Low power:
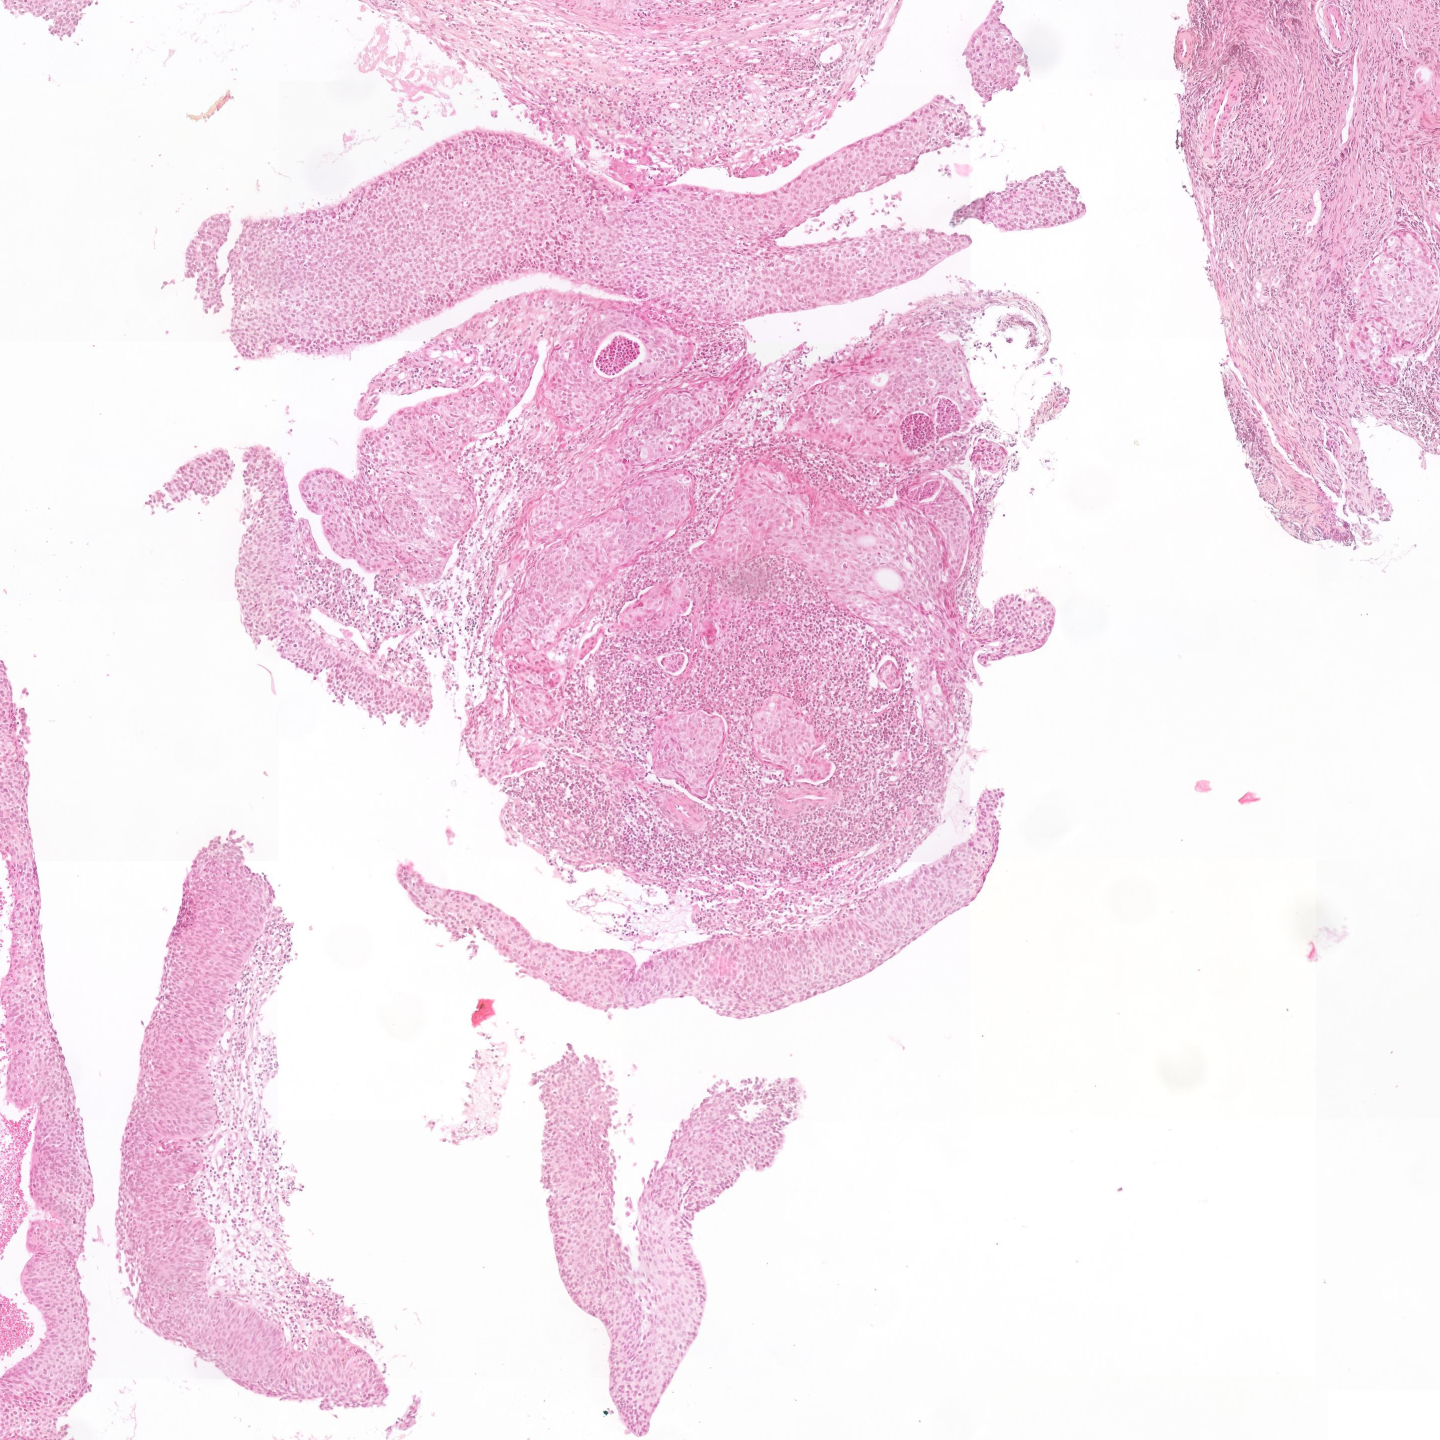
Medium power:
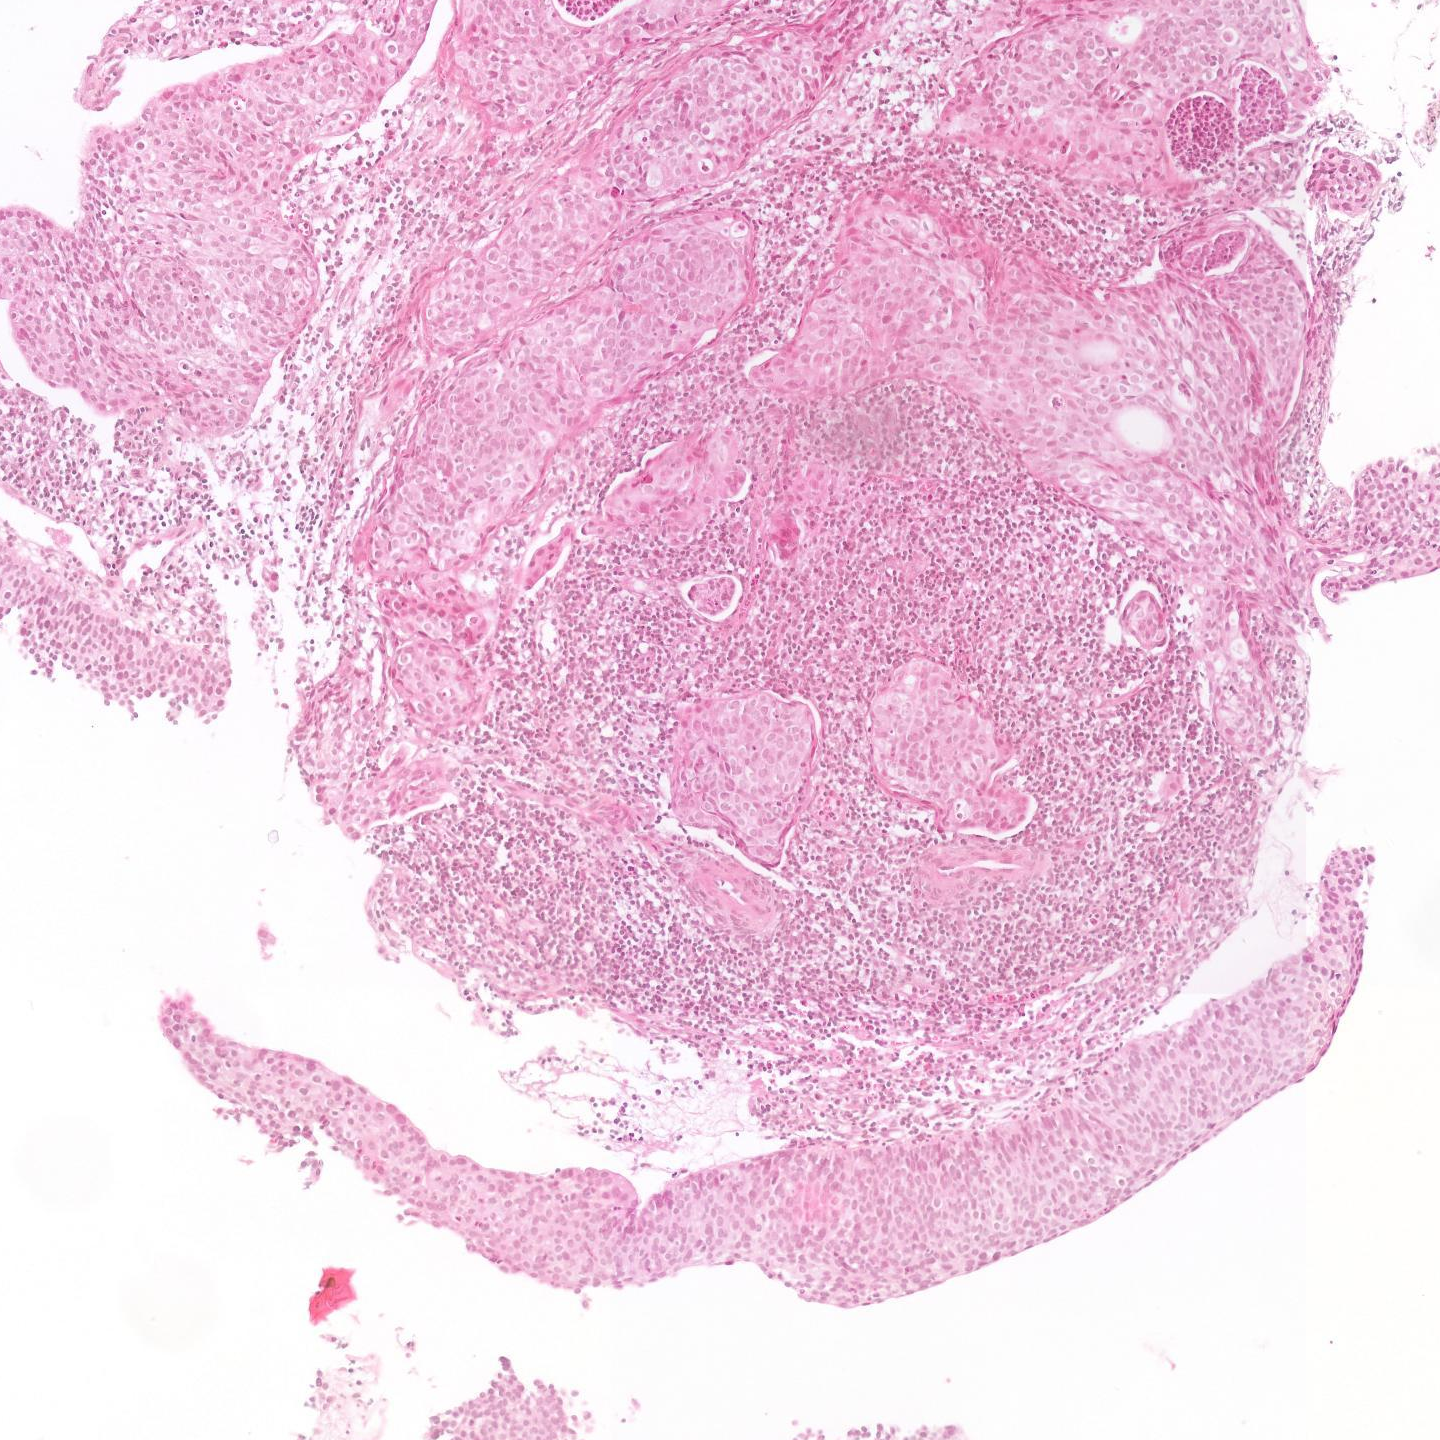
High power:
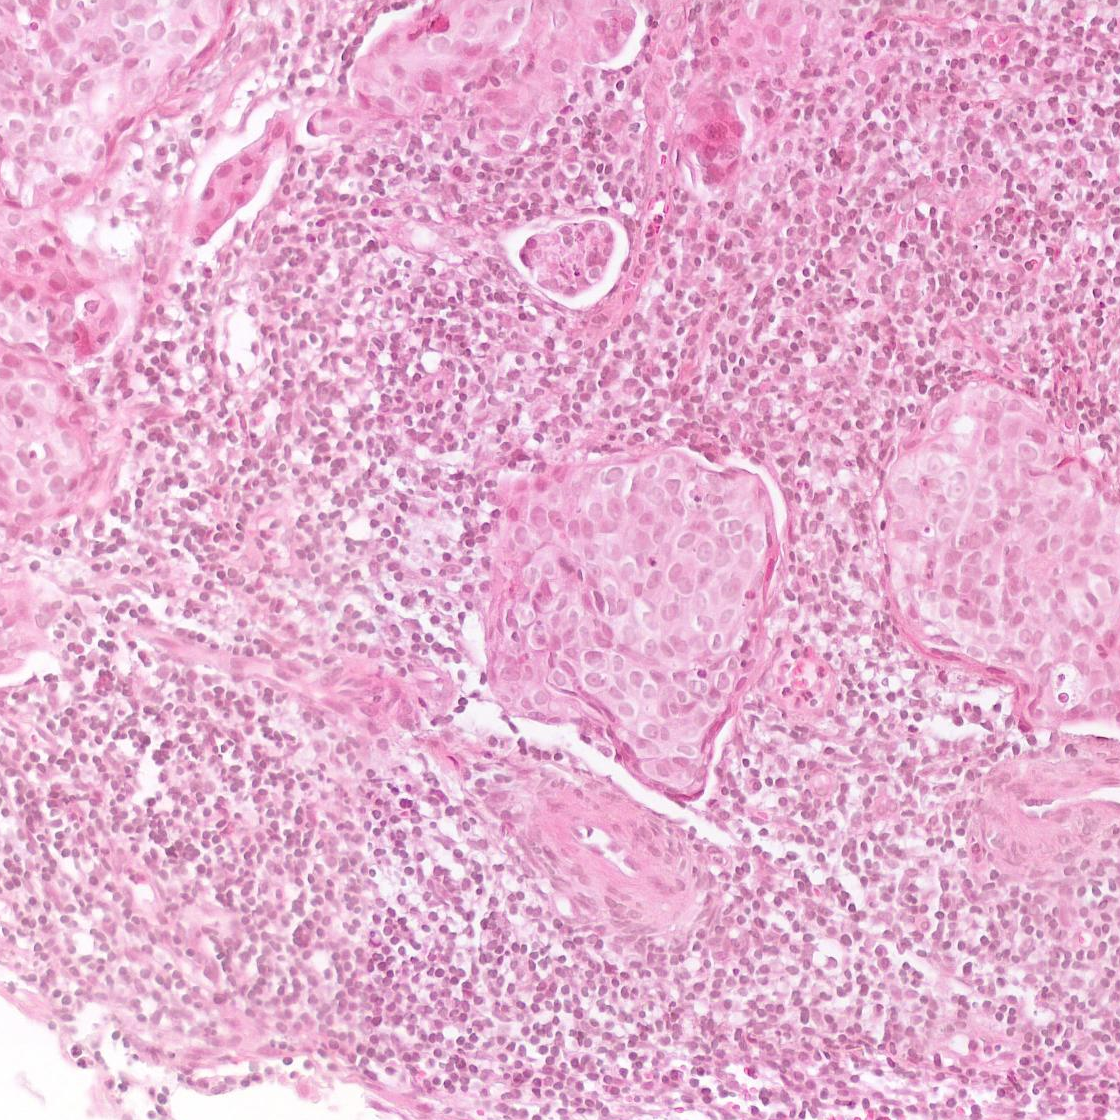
Cervical biopsy.
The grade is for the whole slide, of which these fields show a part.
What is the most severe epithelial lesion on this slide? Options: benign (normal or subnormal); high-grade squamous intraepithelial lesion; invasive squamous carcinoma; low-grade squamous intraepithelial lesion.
Invasive squamous carcinoma.